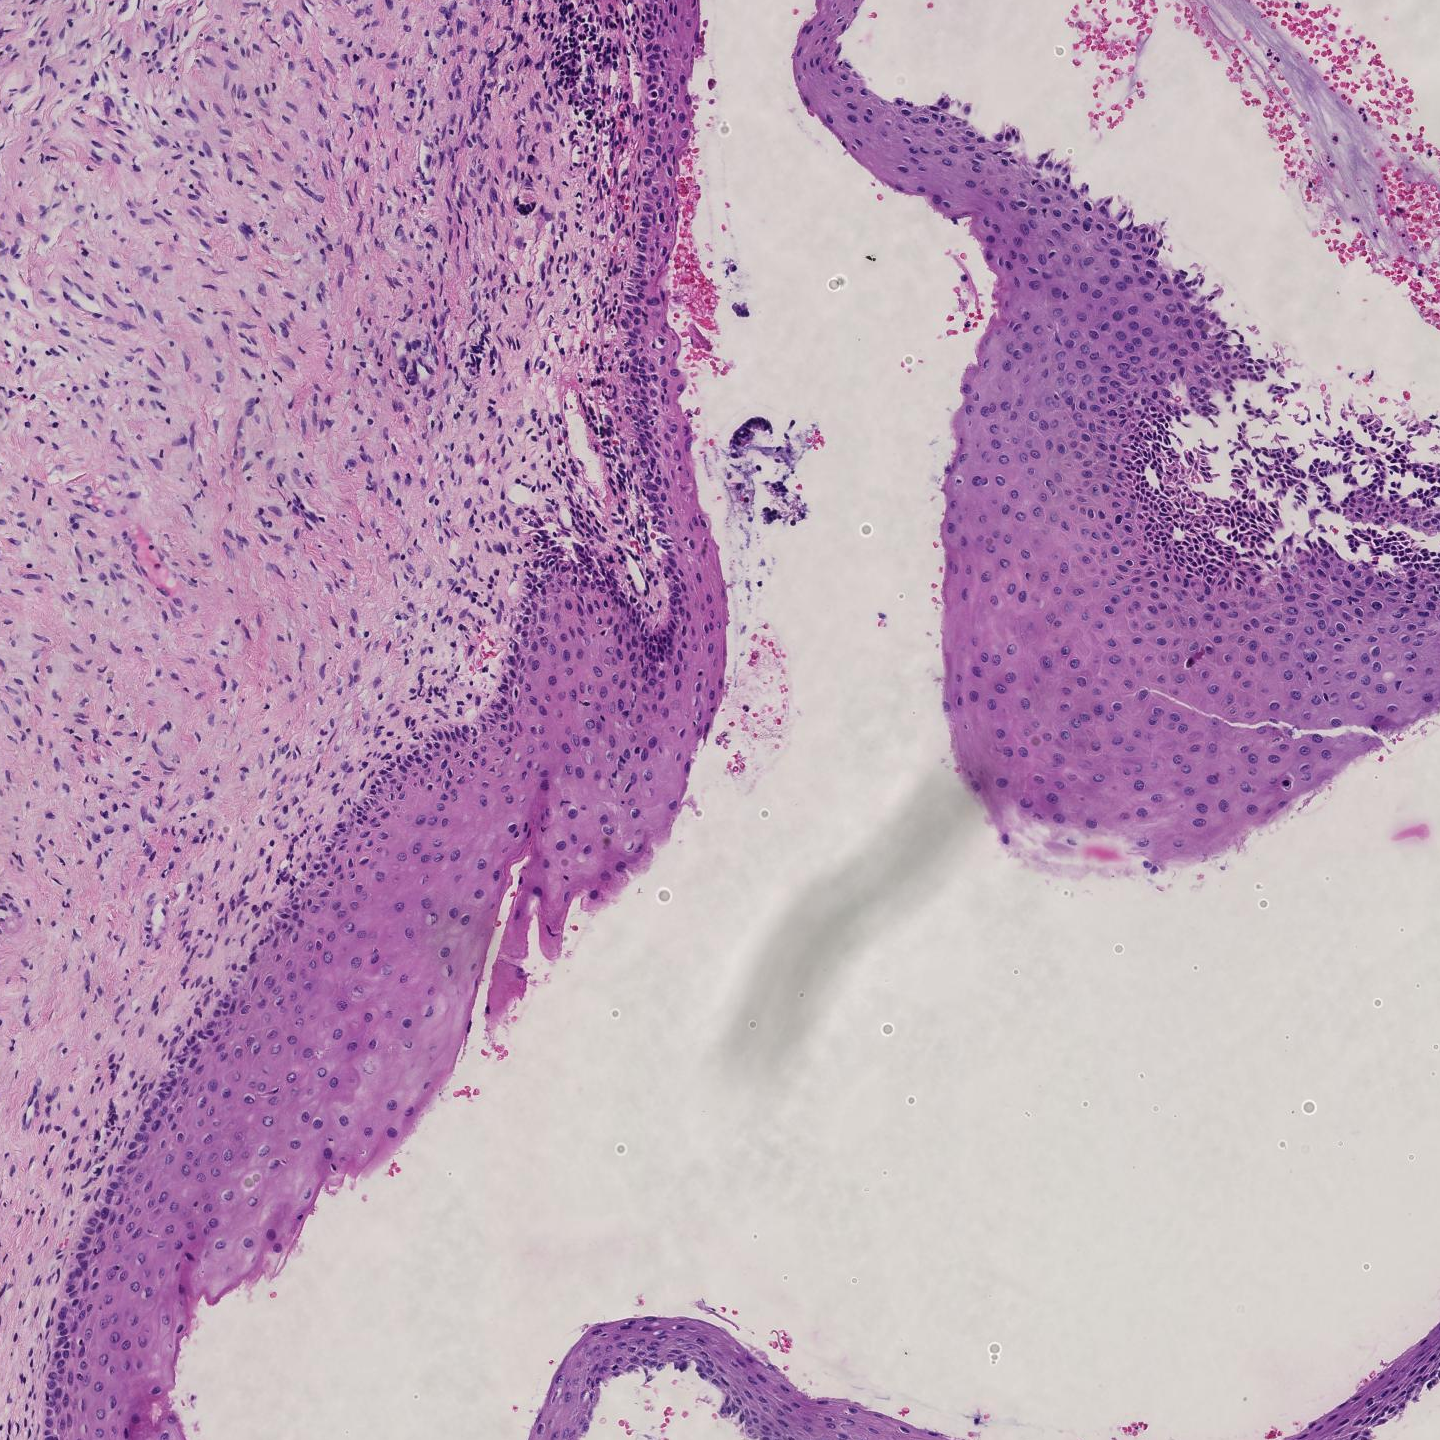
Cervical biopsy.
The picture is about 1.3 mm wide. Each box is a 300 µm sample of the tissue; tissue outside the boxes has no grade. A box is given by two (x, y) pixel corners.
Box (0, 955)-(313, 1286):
Benign (normal or subnormal).
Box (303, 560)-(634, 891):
Benign (normal or subnormal).
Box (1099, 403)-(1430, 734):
Benign (normal or subnormal).